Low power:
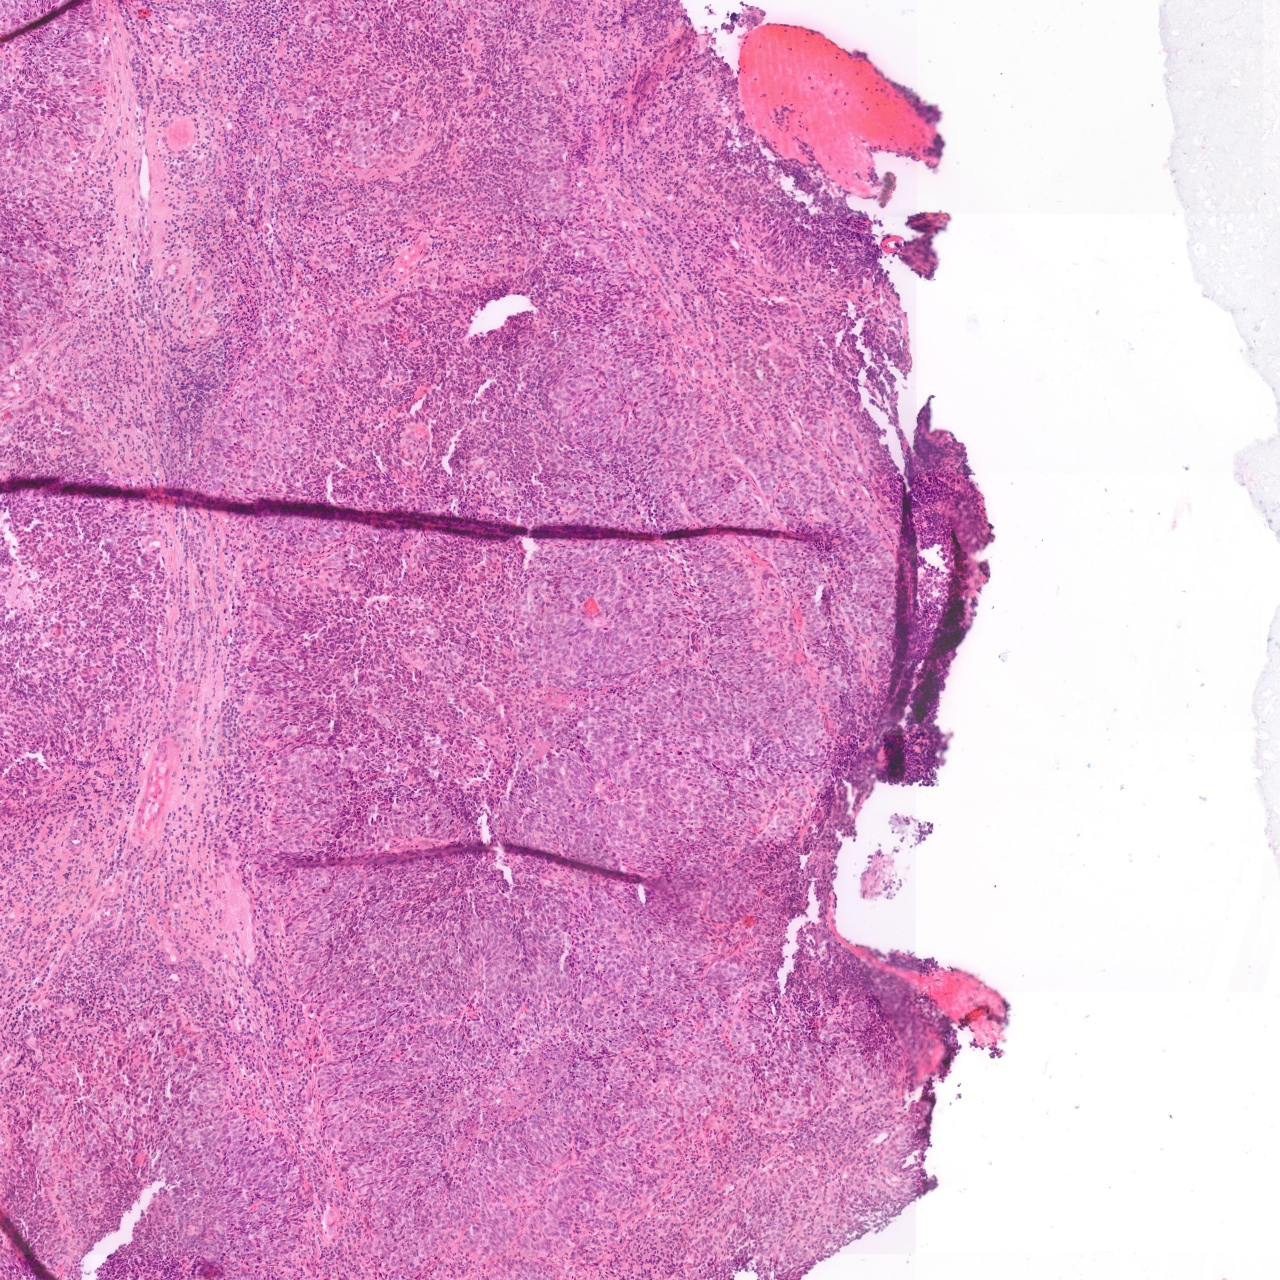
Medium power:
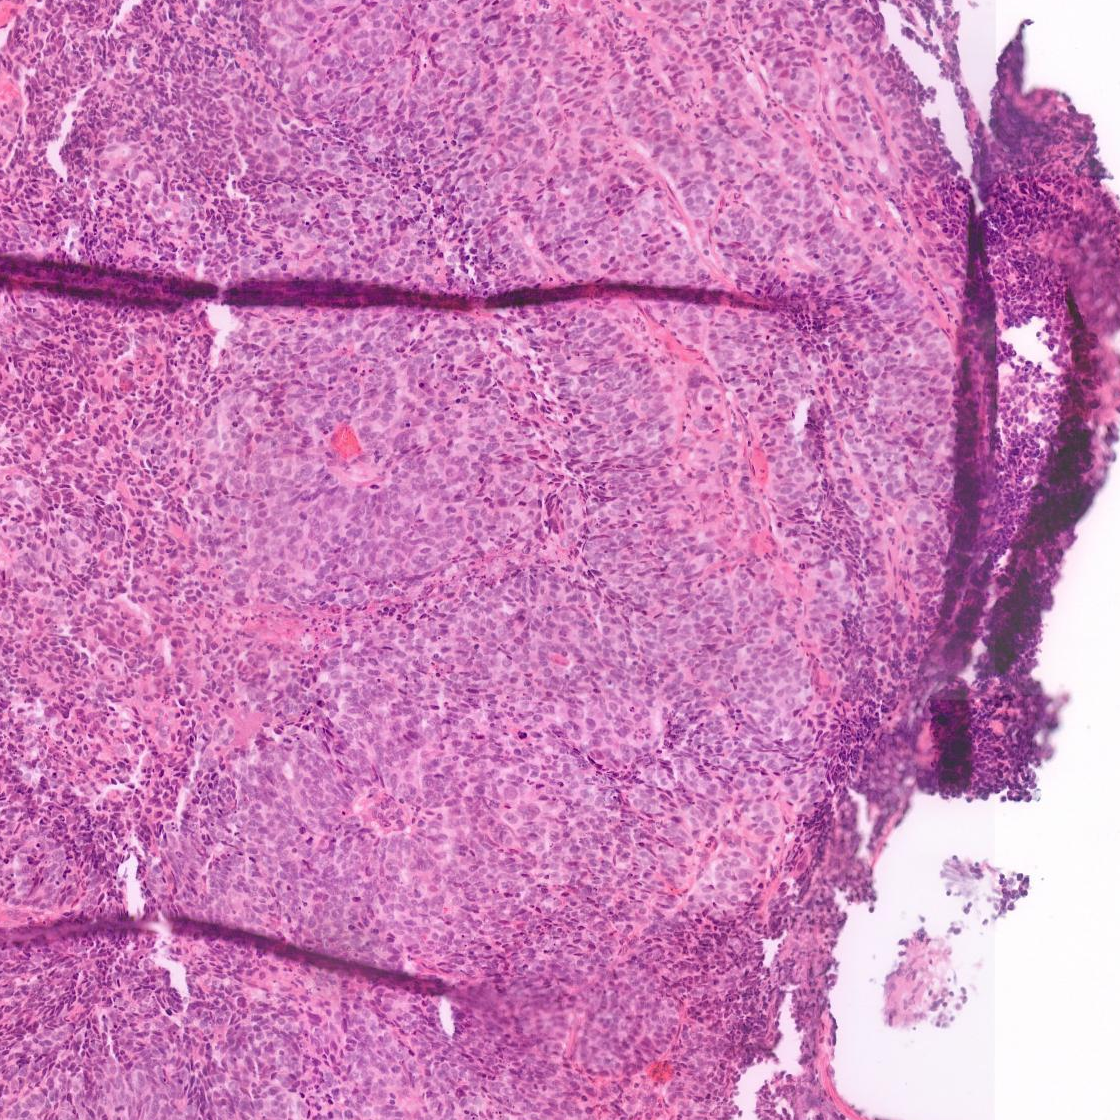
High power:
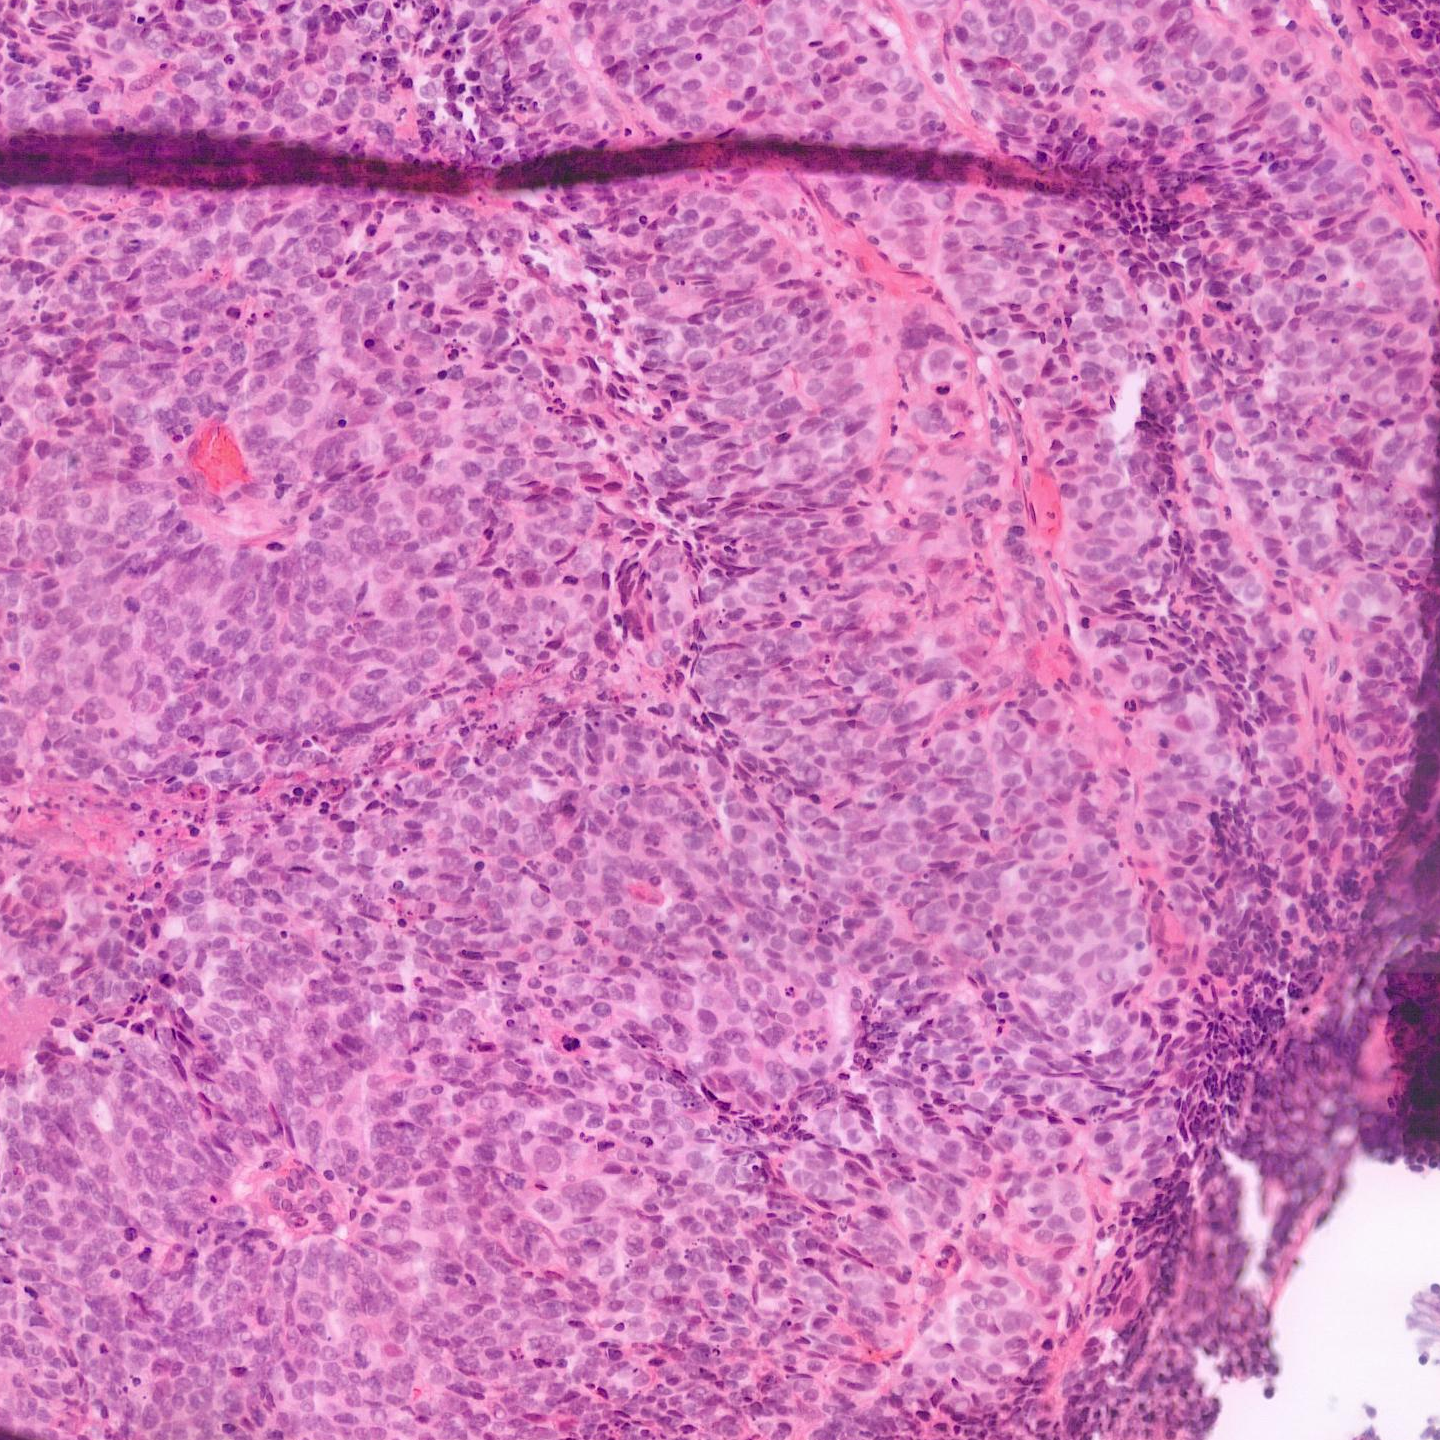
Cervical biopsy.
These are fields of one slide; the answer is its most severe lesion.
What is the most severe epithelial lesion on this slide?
Invasive squamous carcinoma.